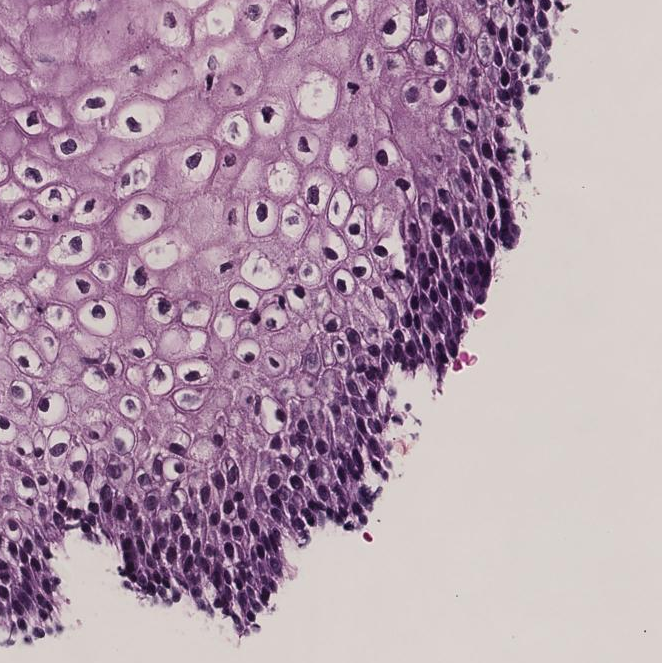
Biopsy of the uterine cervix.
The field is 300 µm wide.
Benign.